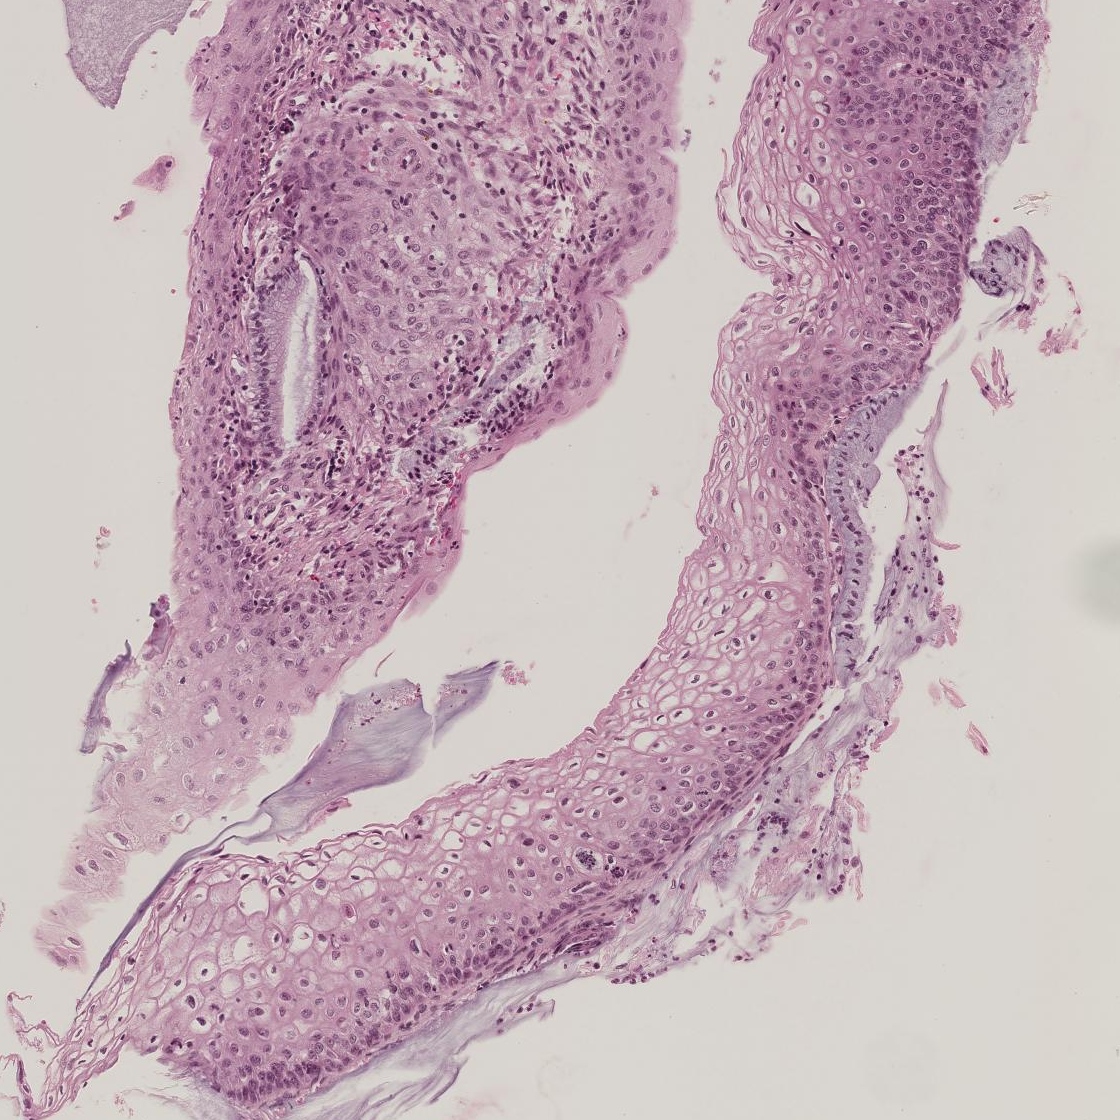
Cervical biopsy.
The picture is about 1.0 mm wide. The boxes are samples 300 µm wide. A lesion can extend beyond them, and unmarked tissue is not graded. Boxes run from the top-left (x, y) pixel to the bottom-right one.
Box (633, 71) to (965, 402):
LSIL (low-grade squamous intraepithelial lesion).
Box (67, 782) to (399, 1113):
LSIL (low-grade squamous intraepithelial lesion).
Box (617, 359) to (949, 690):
LSIL (low-grade squamous intraepithelial lesion).
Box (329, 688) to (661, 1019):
LSIL (low-grade squamous intraepithelial lesion).